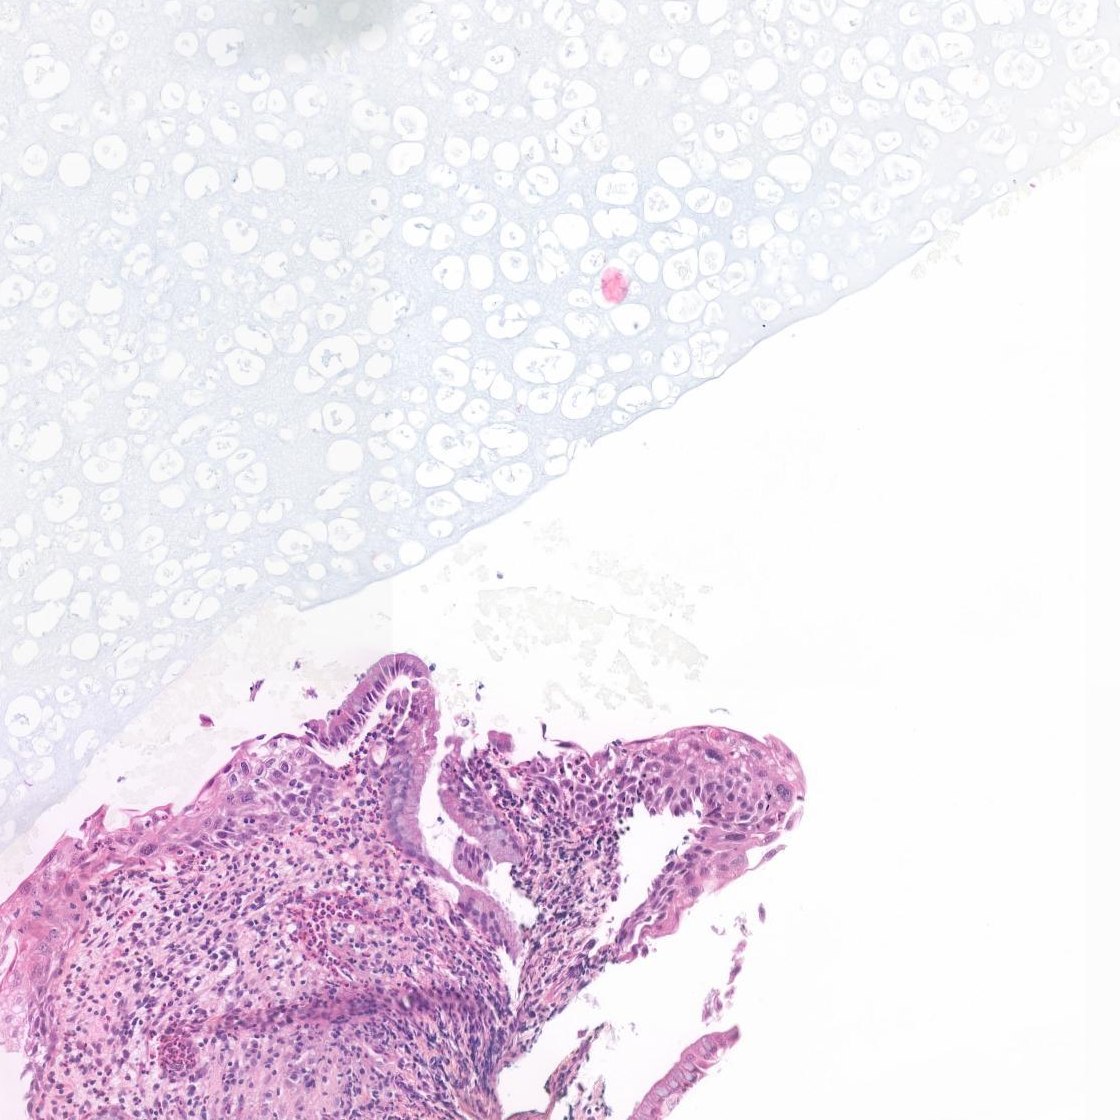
Cervical biopsy.
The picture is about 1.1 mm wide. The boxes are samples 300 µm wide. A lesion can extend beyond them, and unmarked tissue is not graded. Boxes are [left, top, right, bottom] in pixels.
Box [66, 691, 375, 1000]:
LSIL (low-grade squamous intraepithelial lesion).
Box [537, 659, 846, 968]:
LSIL (low-grade squamous intraepithelial lesion).